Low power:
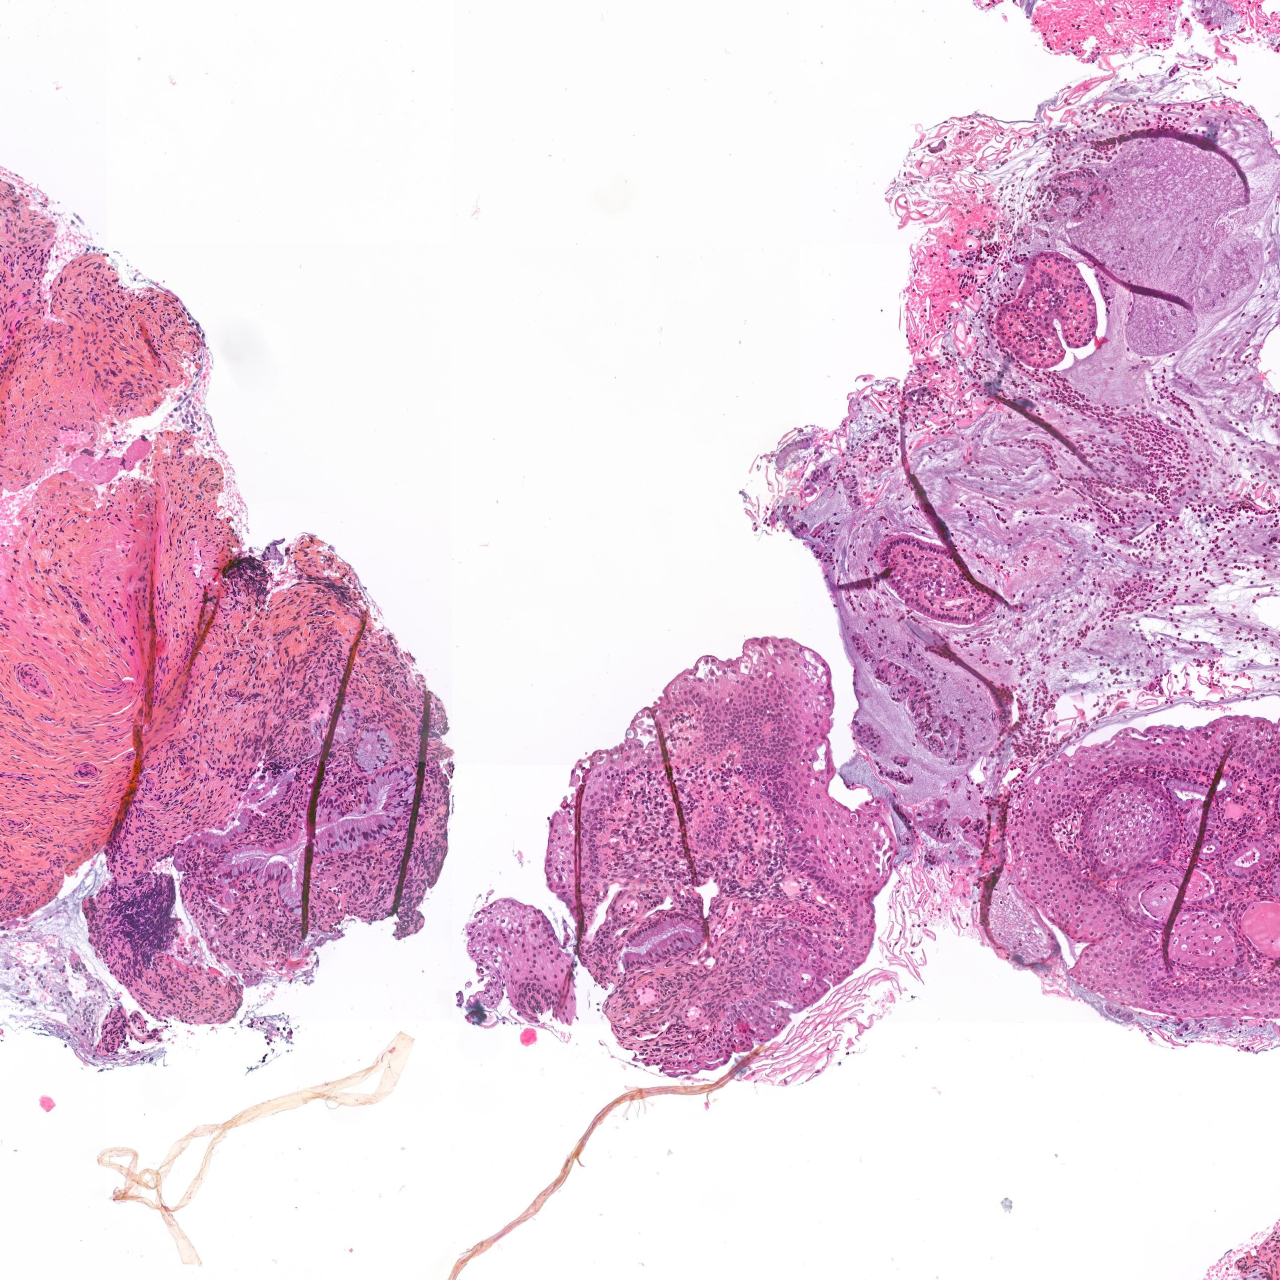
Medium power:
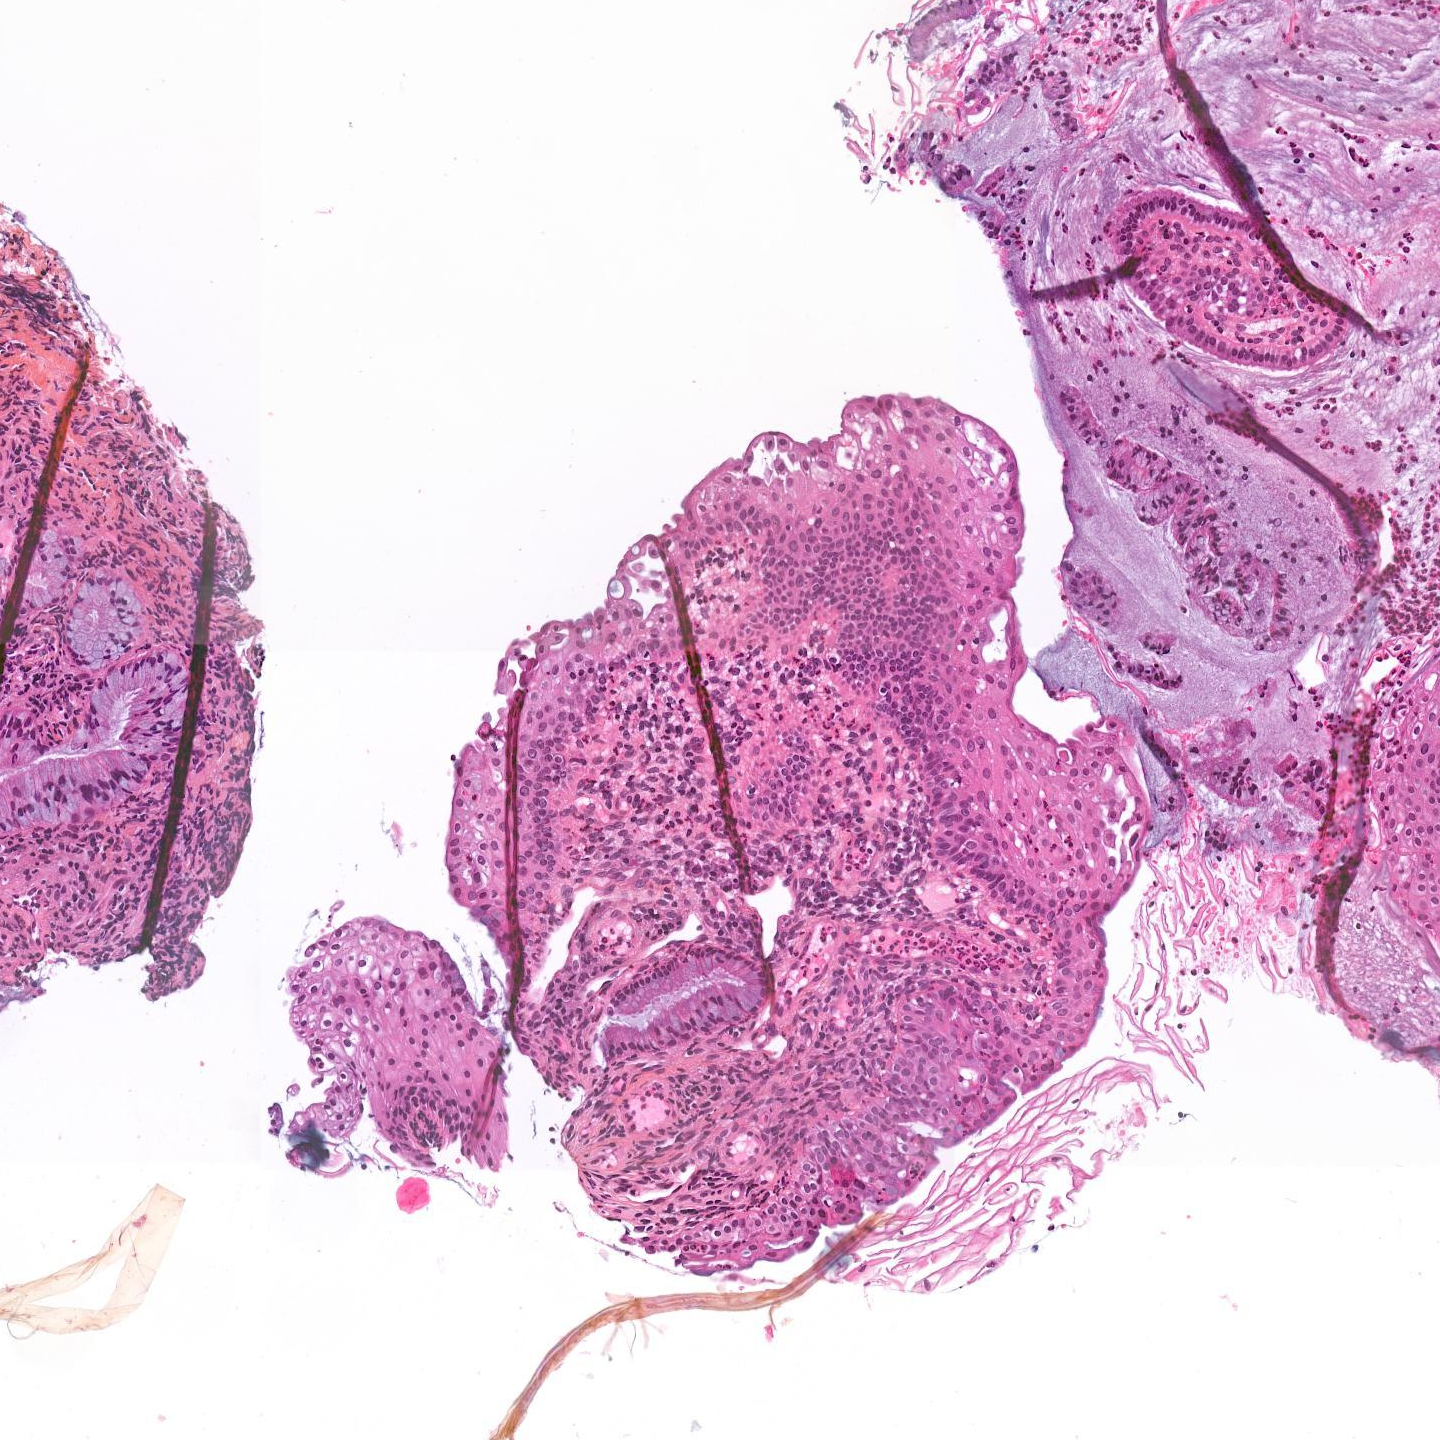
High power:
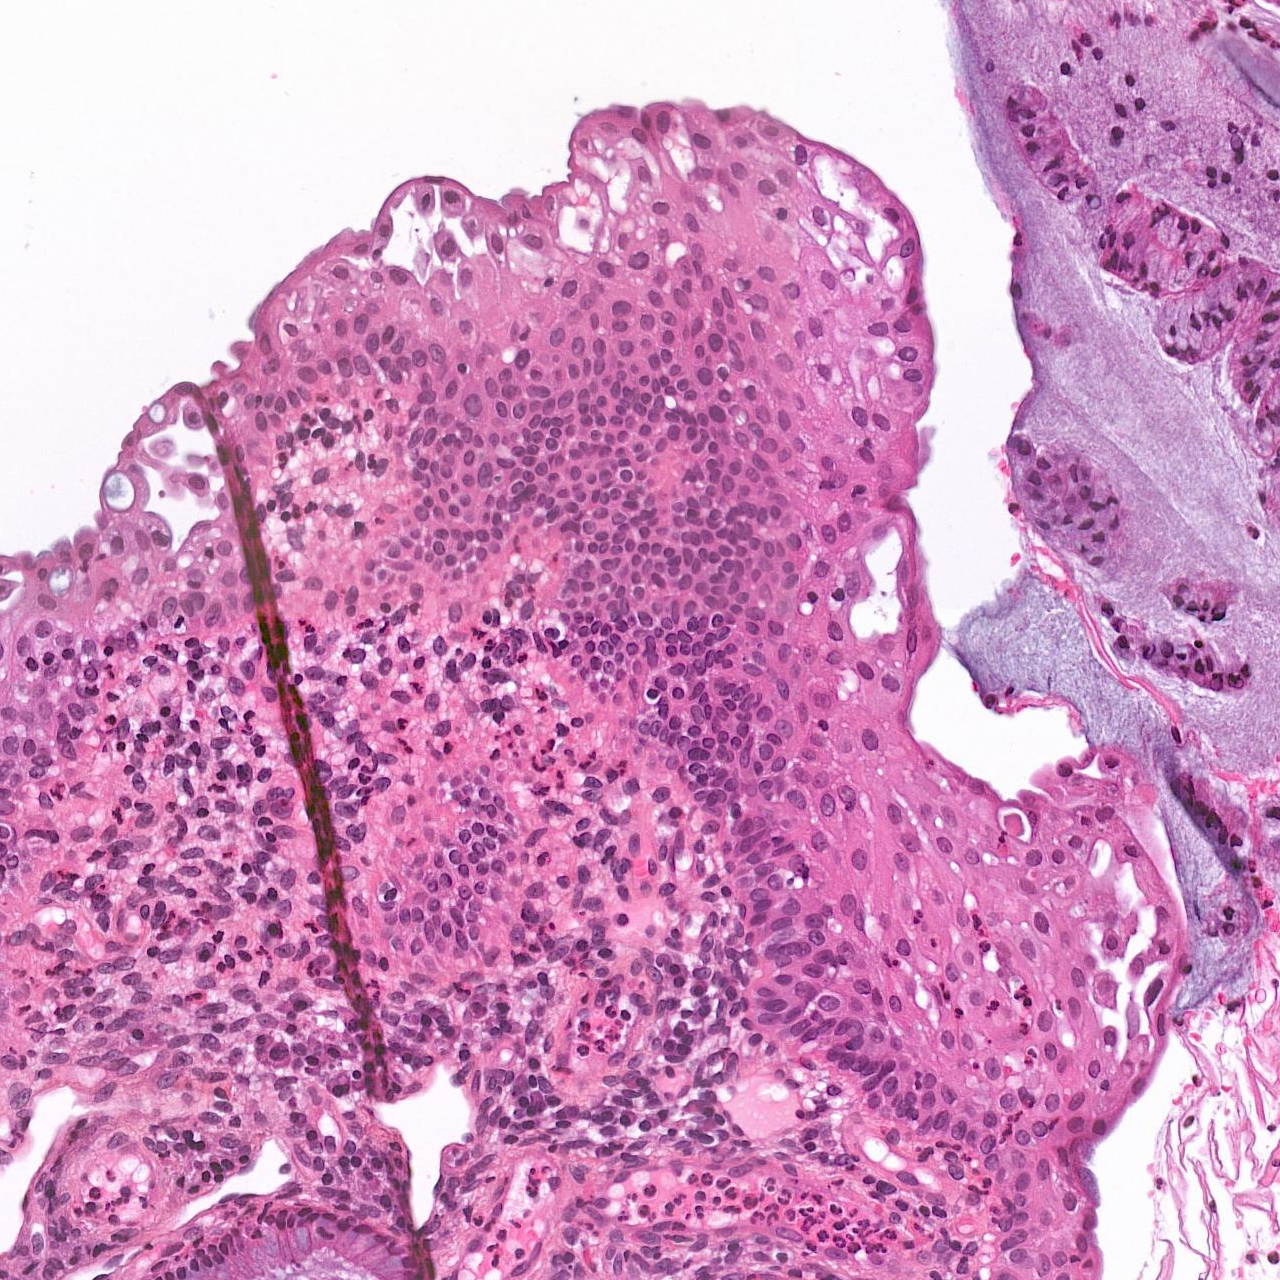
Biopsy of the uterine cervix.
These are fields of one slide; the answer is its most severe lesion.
Most severe finding on the slide: benign.